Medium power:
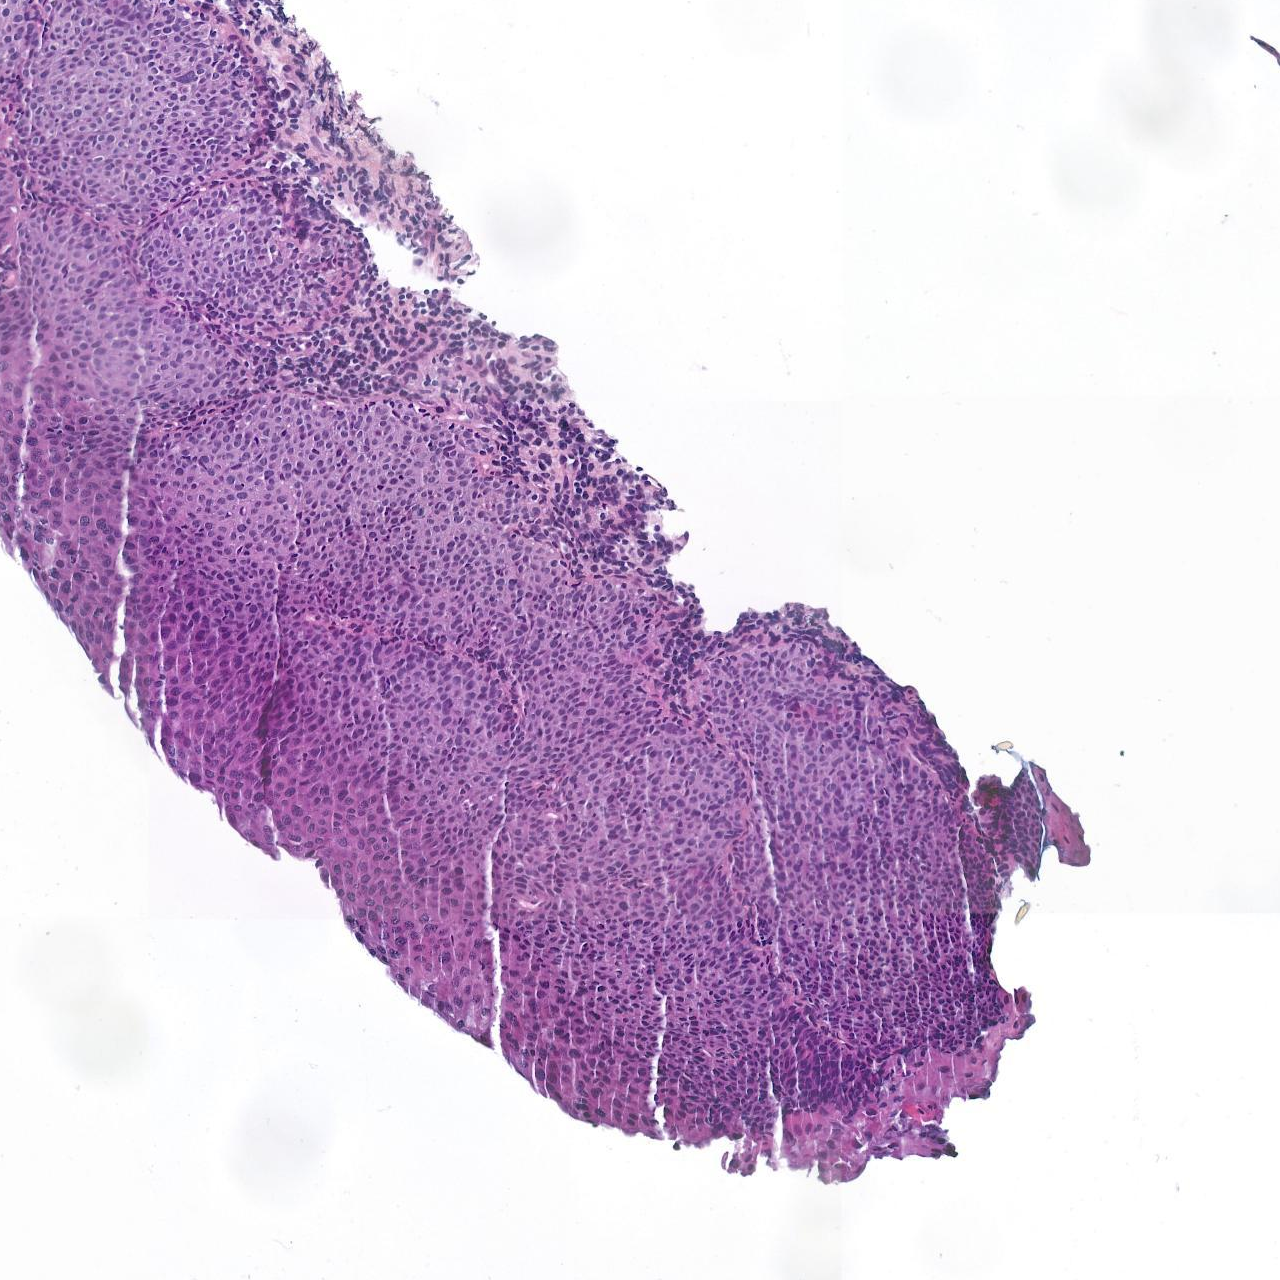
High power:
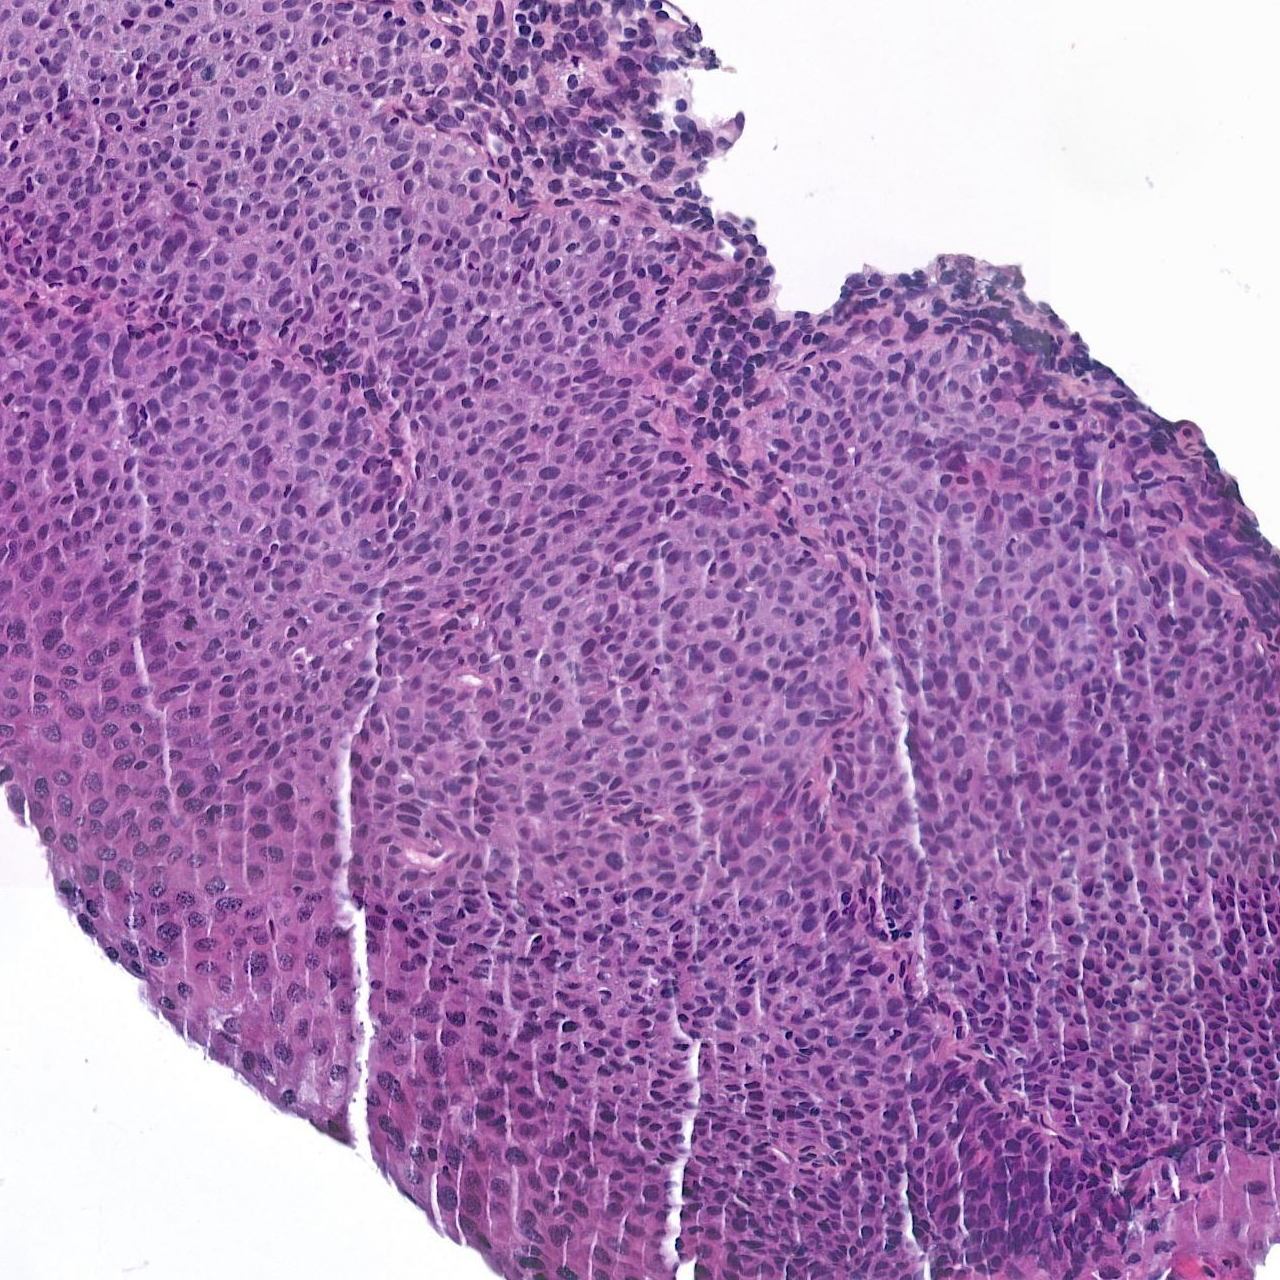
Biopsy of the uterine cervix.
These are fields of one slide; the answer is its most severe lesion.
Slide grade: high-grade squamous intraepithelial lesion.